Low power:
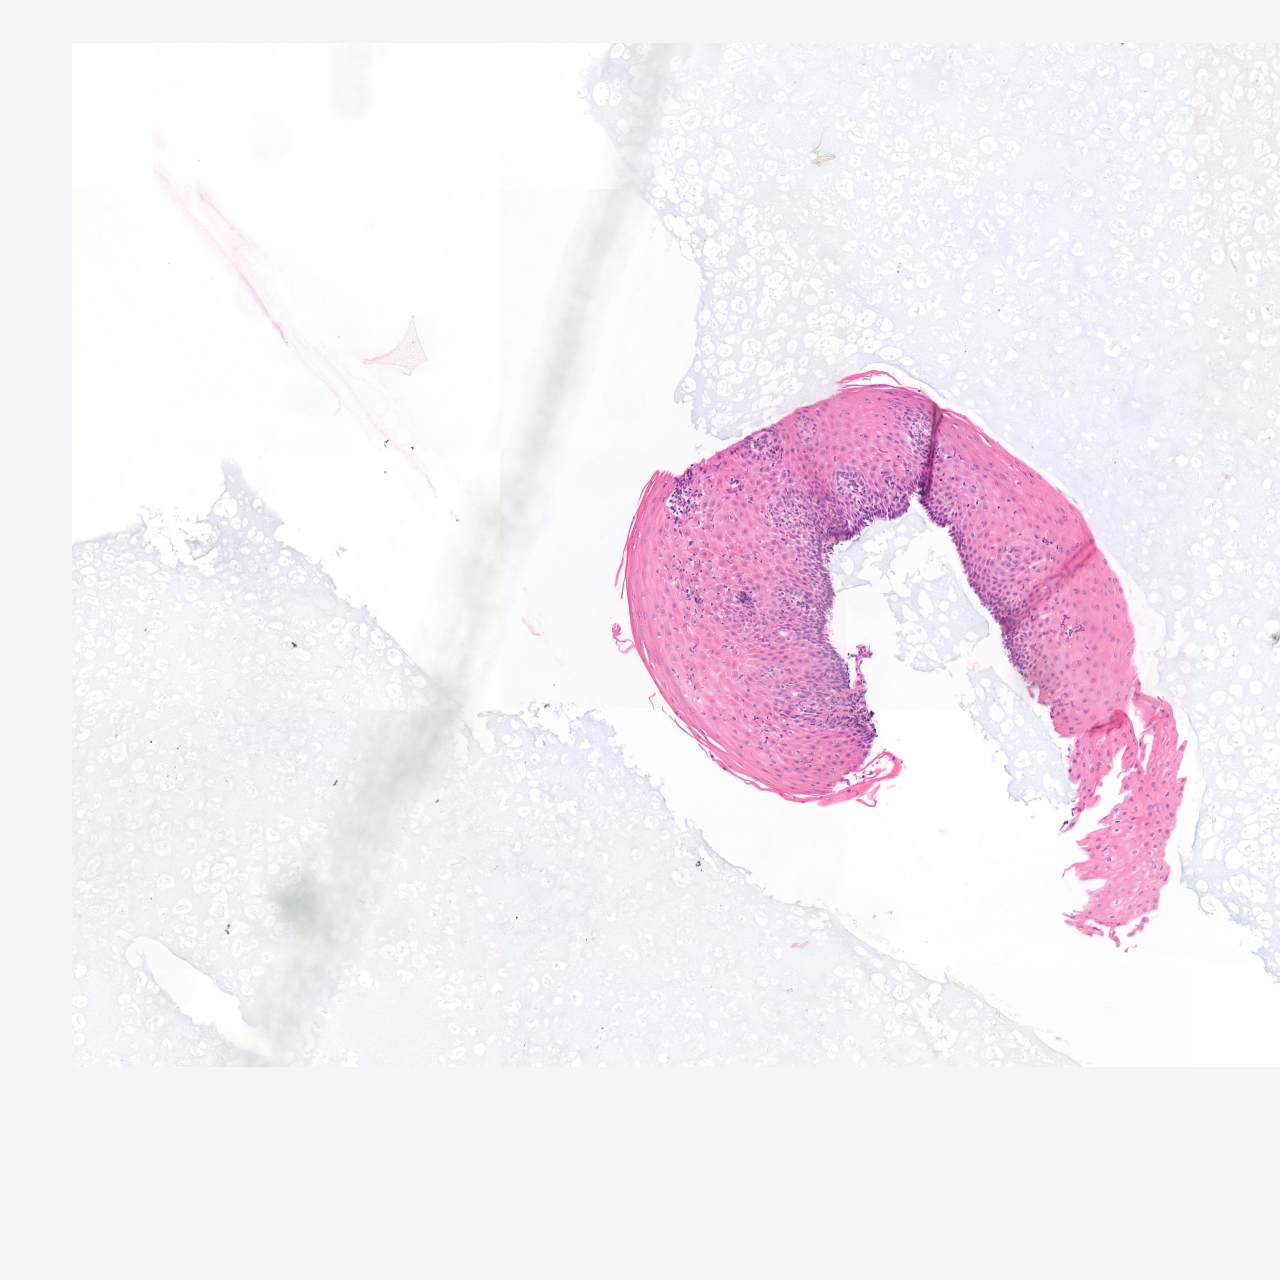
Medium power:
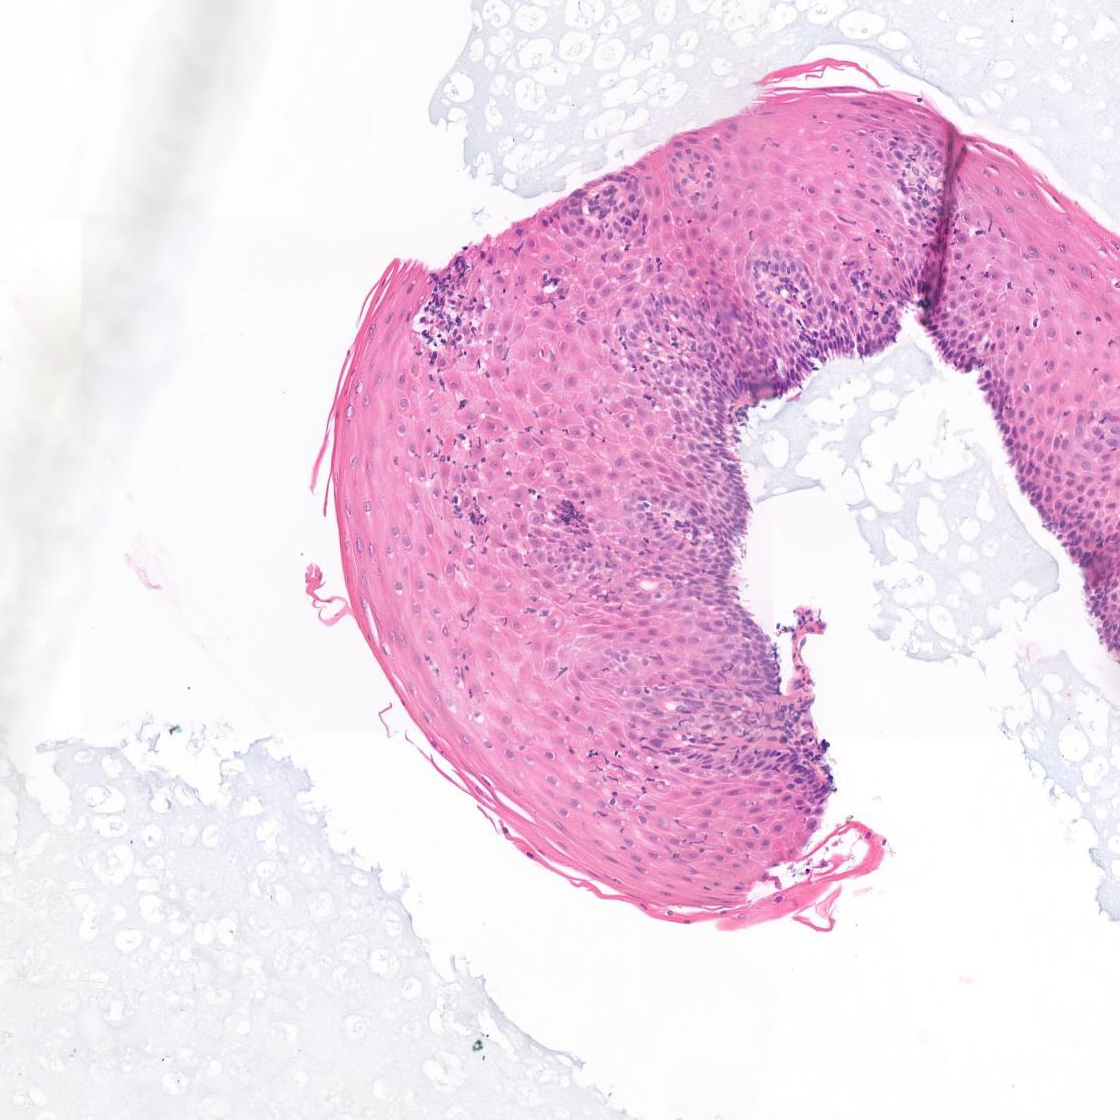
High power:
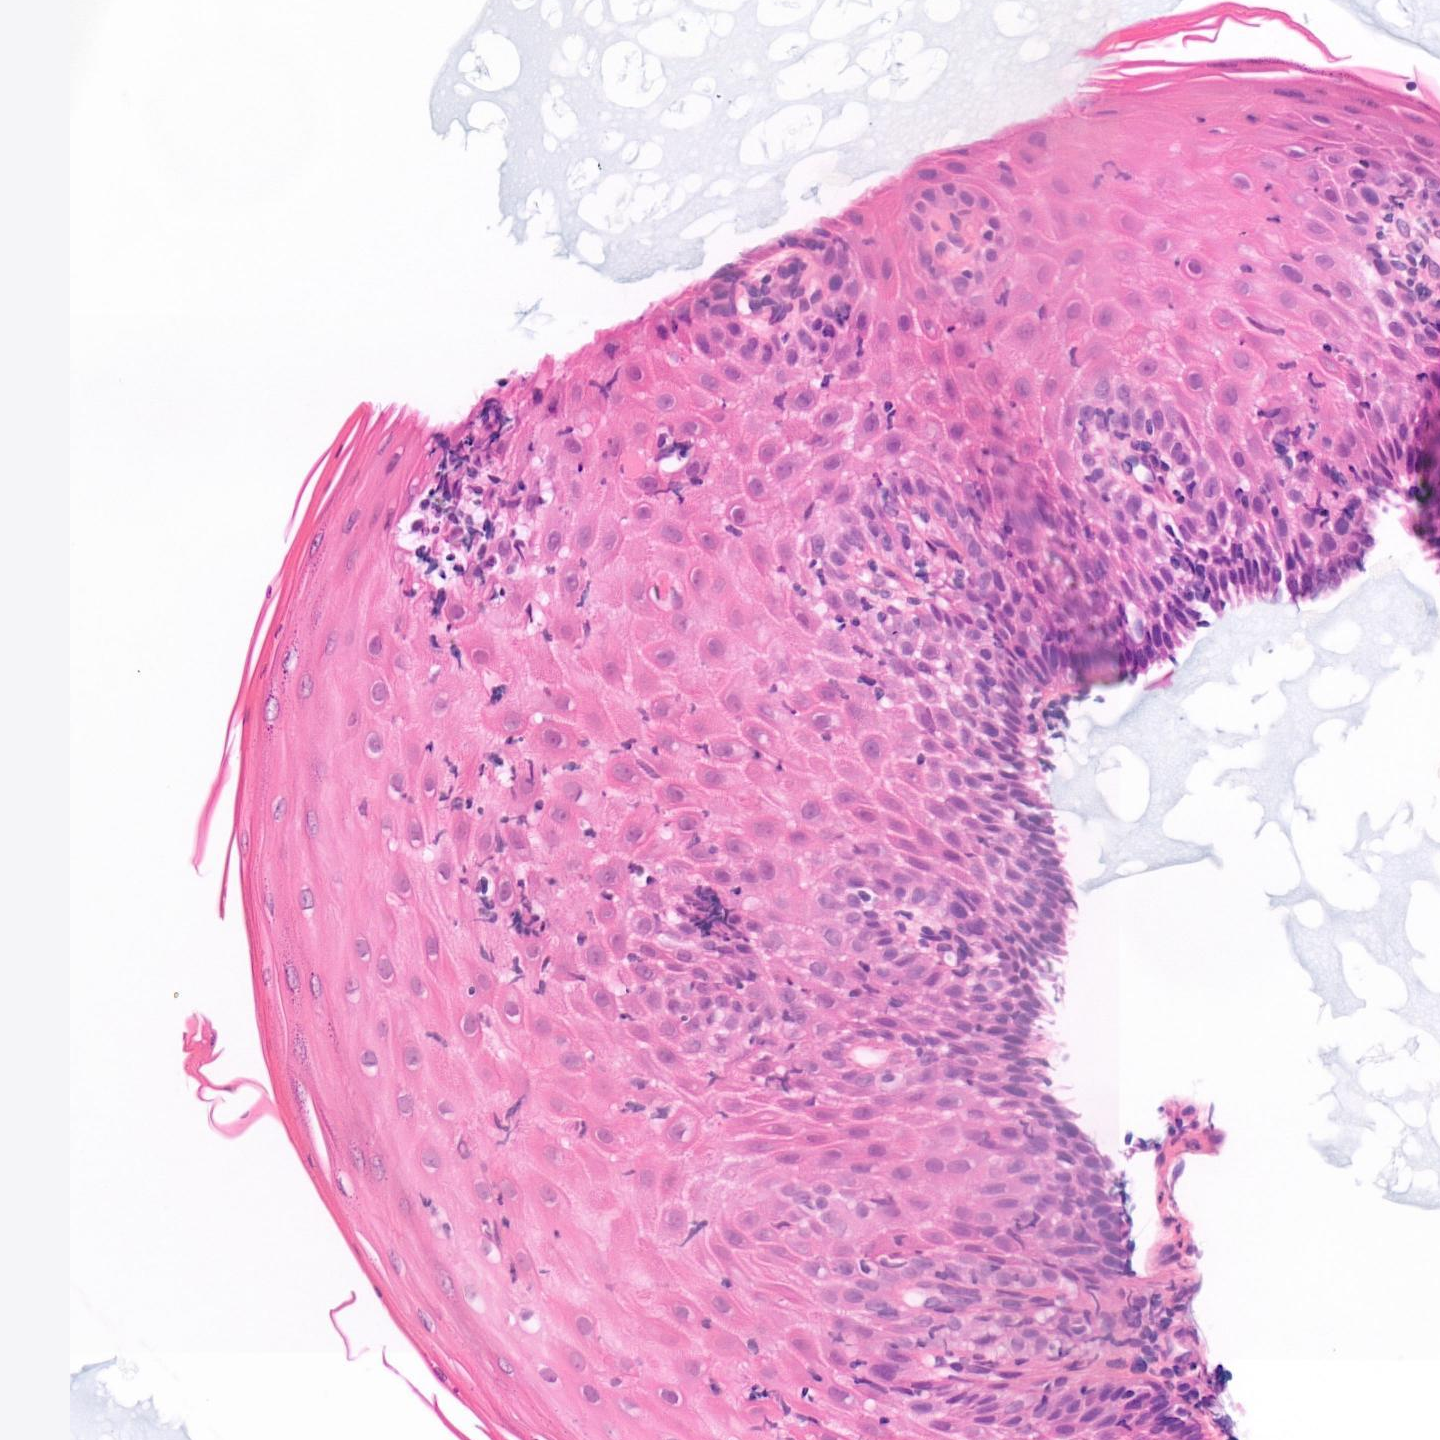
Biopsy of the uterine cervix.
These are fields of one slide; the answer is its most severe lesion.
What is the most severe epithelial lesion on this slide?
Slide grade: benign.